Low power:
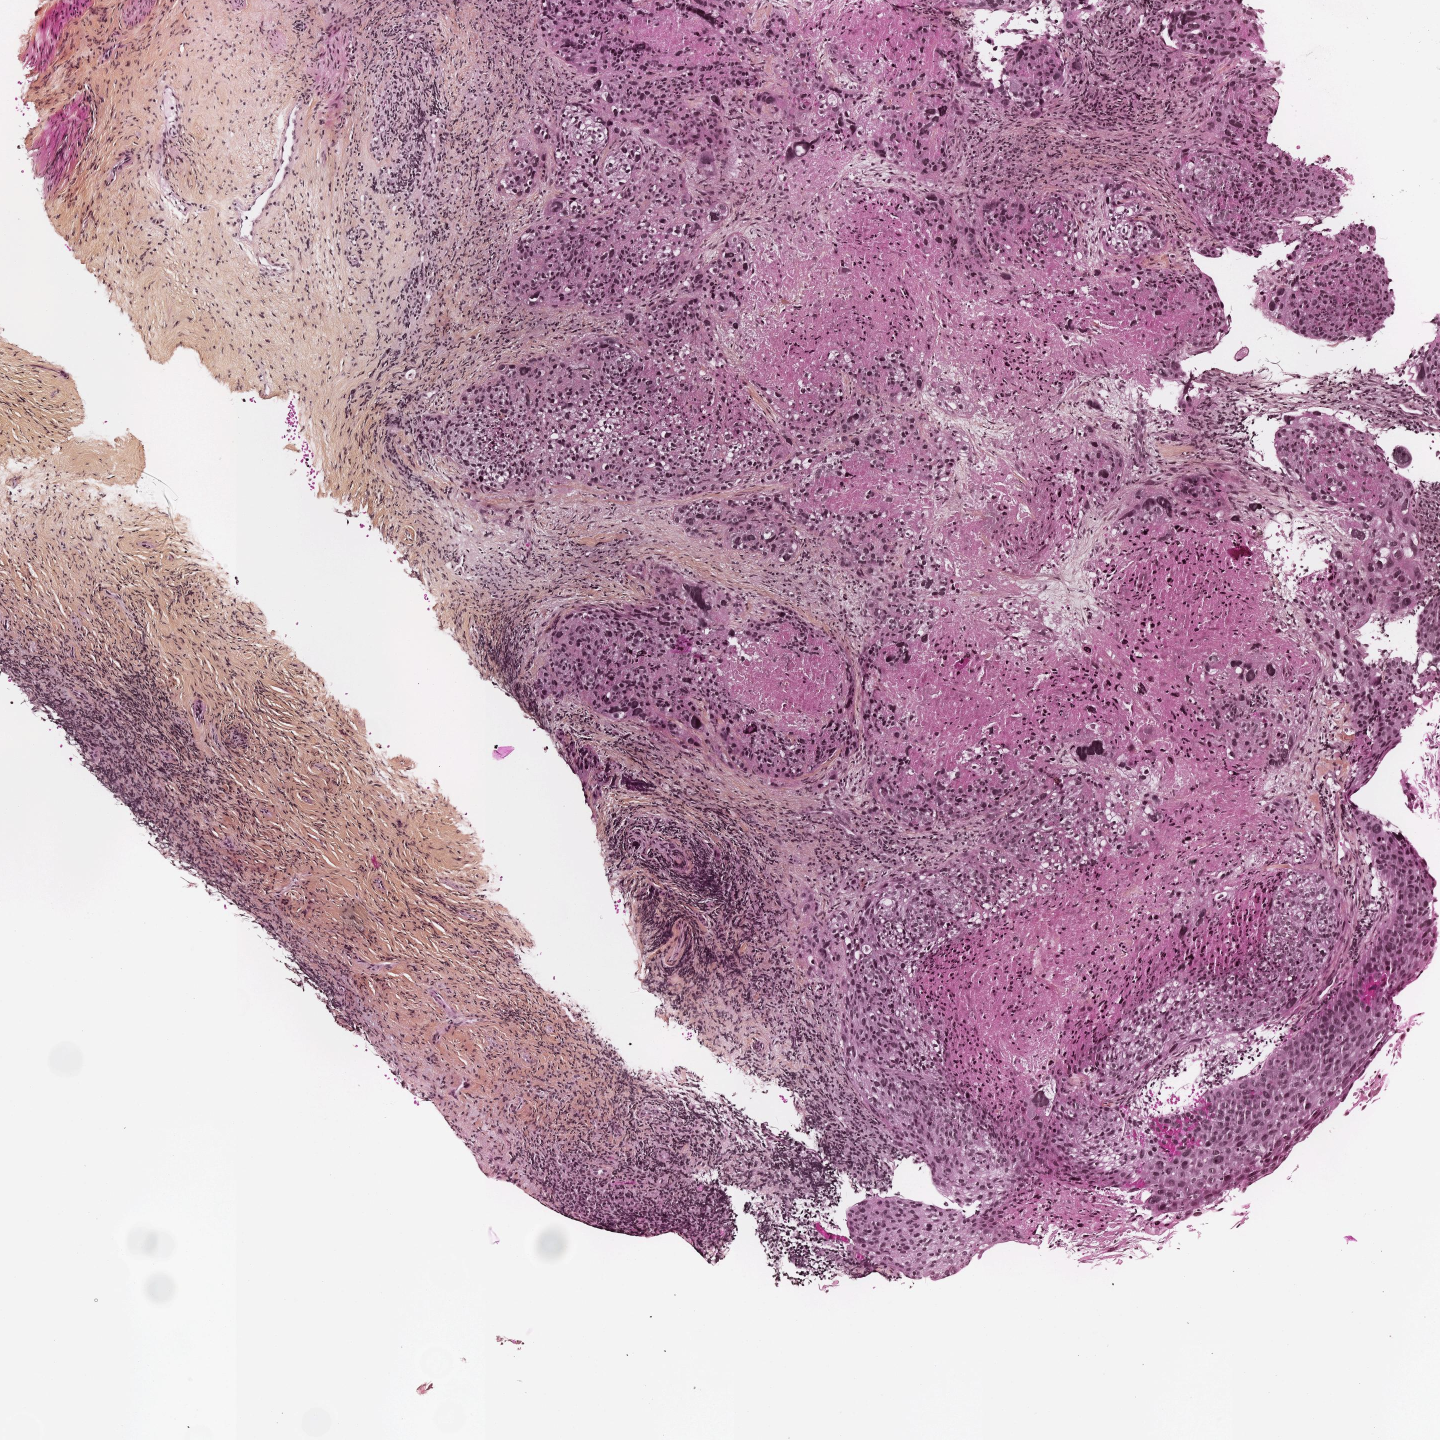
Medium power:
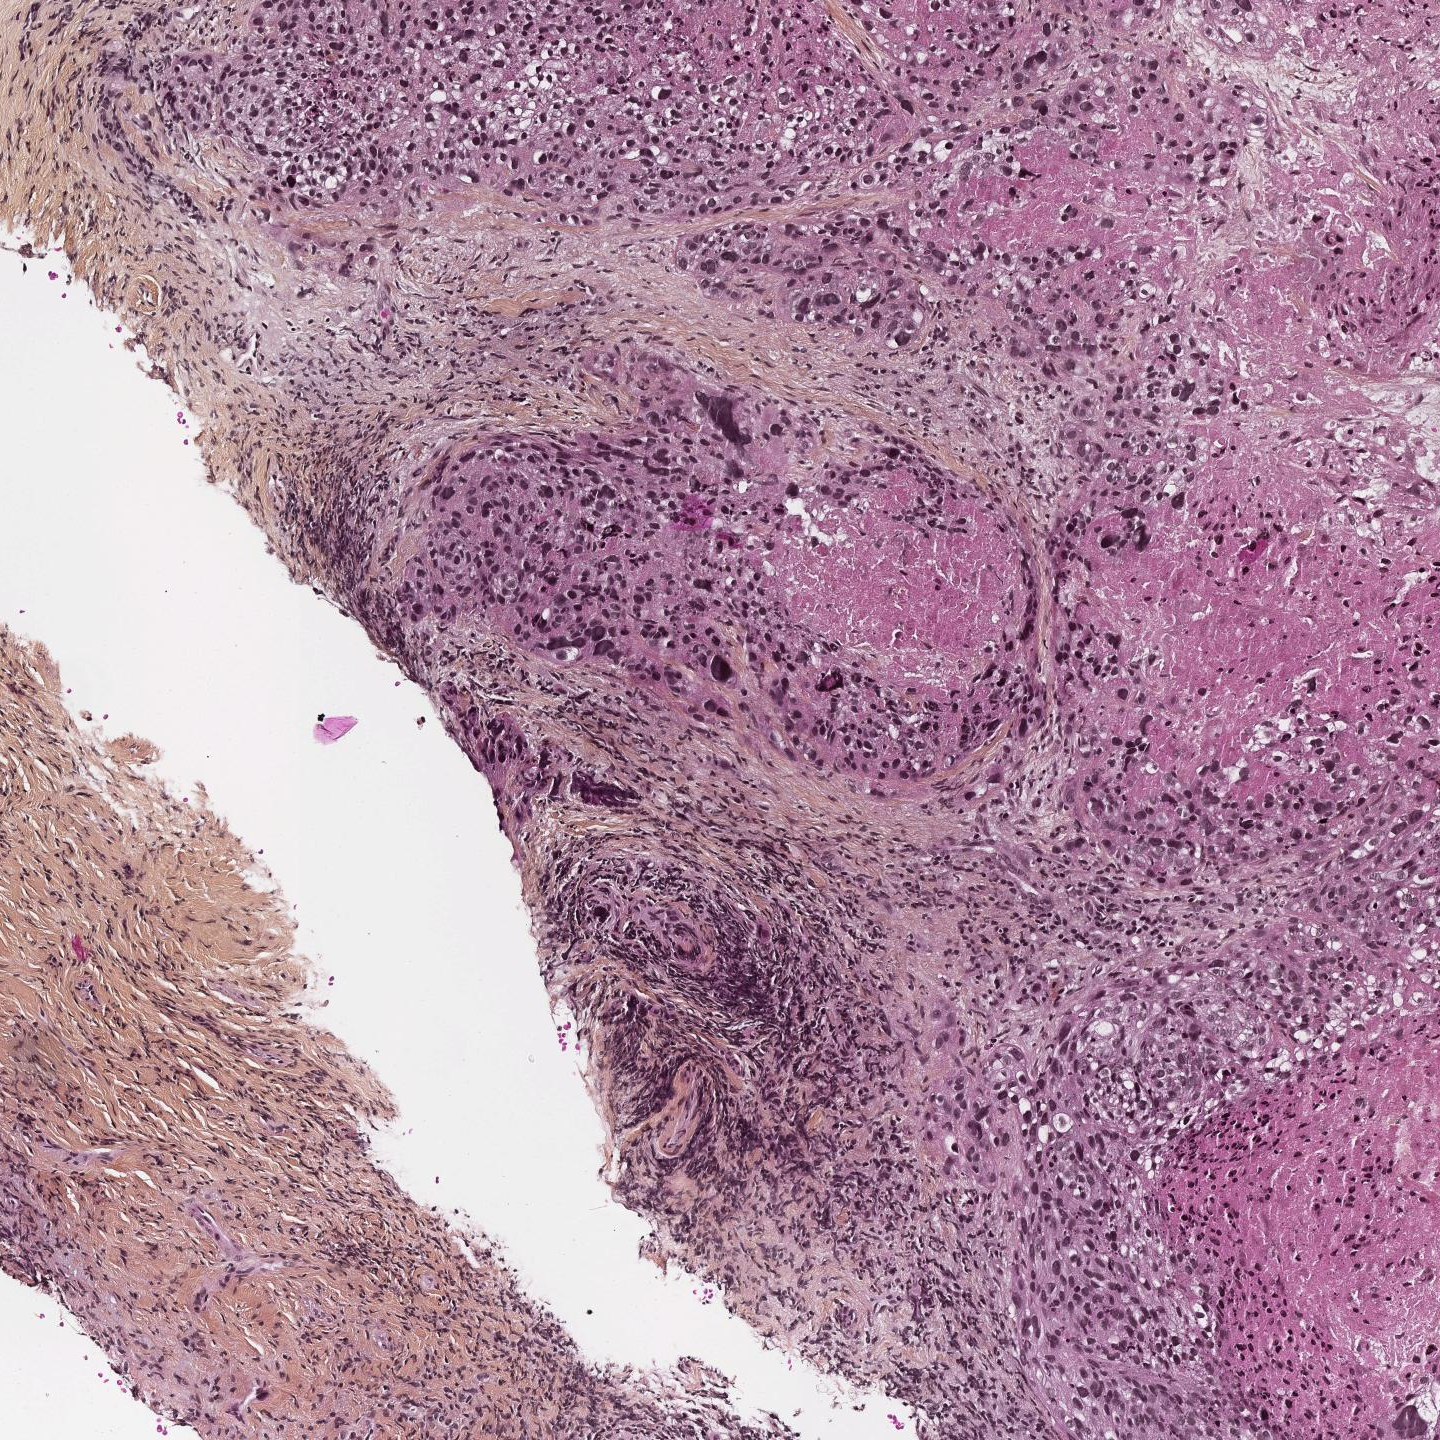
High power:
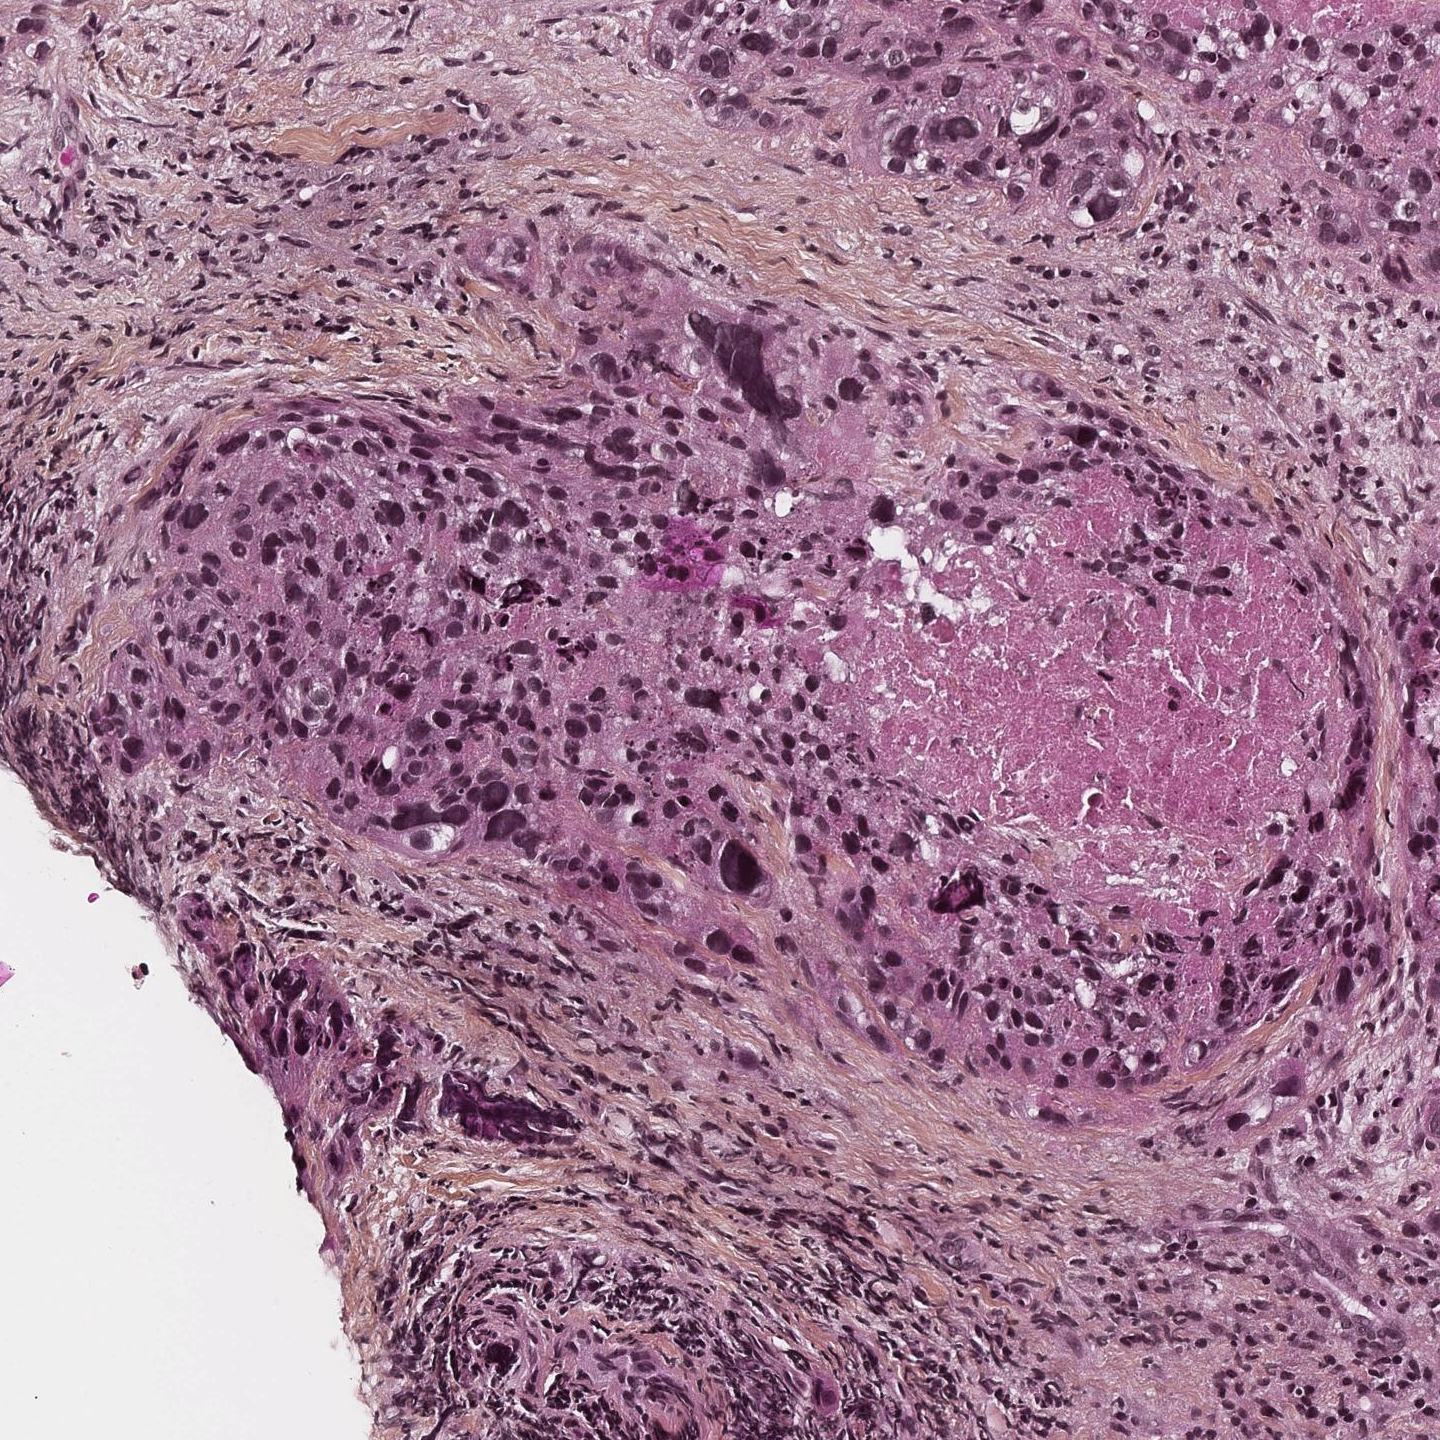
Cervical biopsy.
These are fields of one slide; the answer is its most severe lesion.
Slide grade: invasive squamous carcinoma.